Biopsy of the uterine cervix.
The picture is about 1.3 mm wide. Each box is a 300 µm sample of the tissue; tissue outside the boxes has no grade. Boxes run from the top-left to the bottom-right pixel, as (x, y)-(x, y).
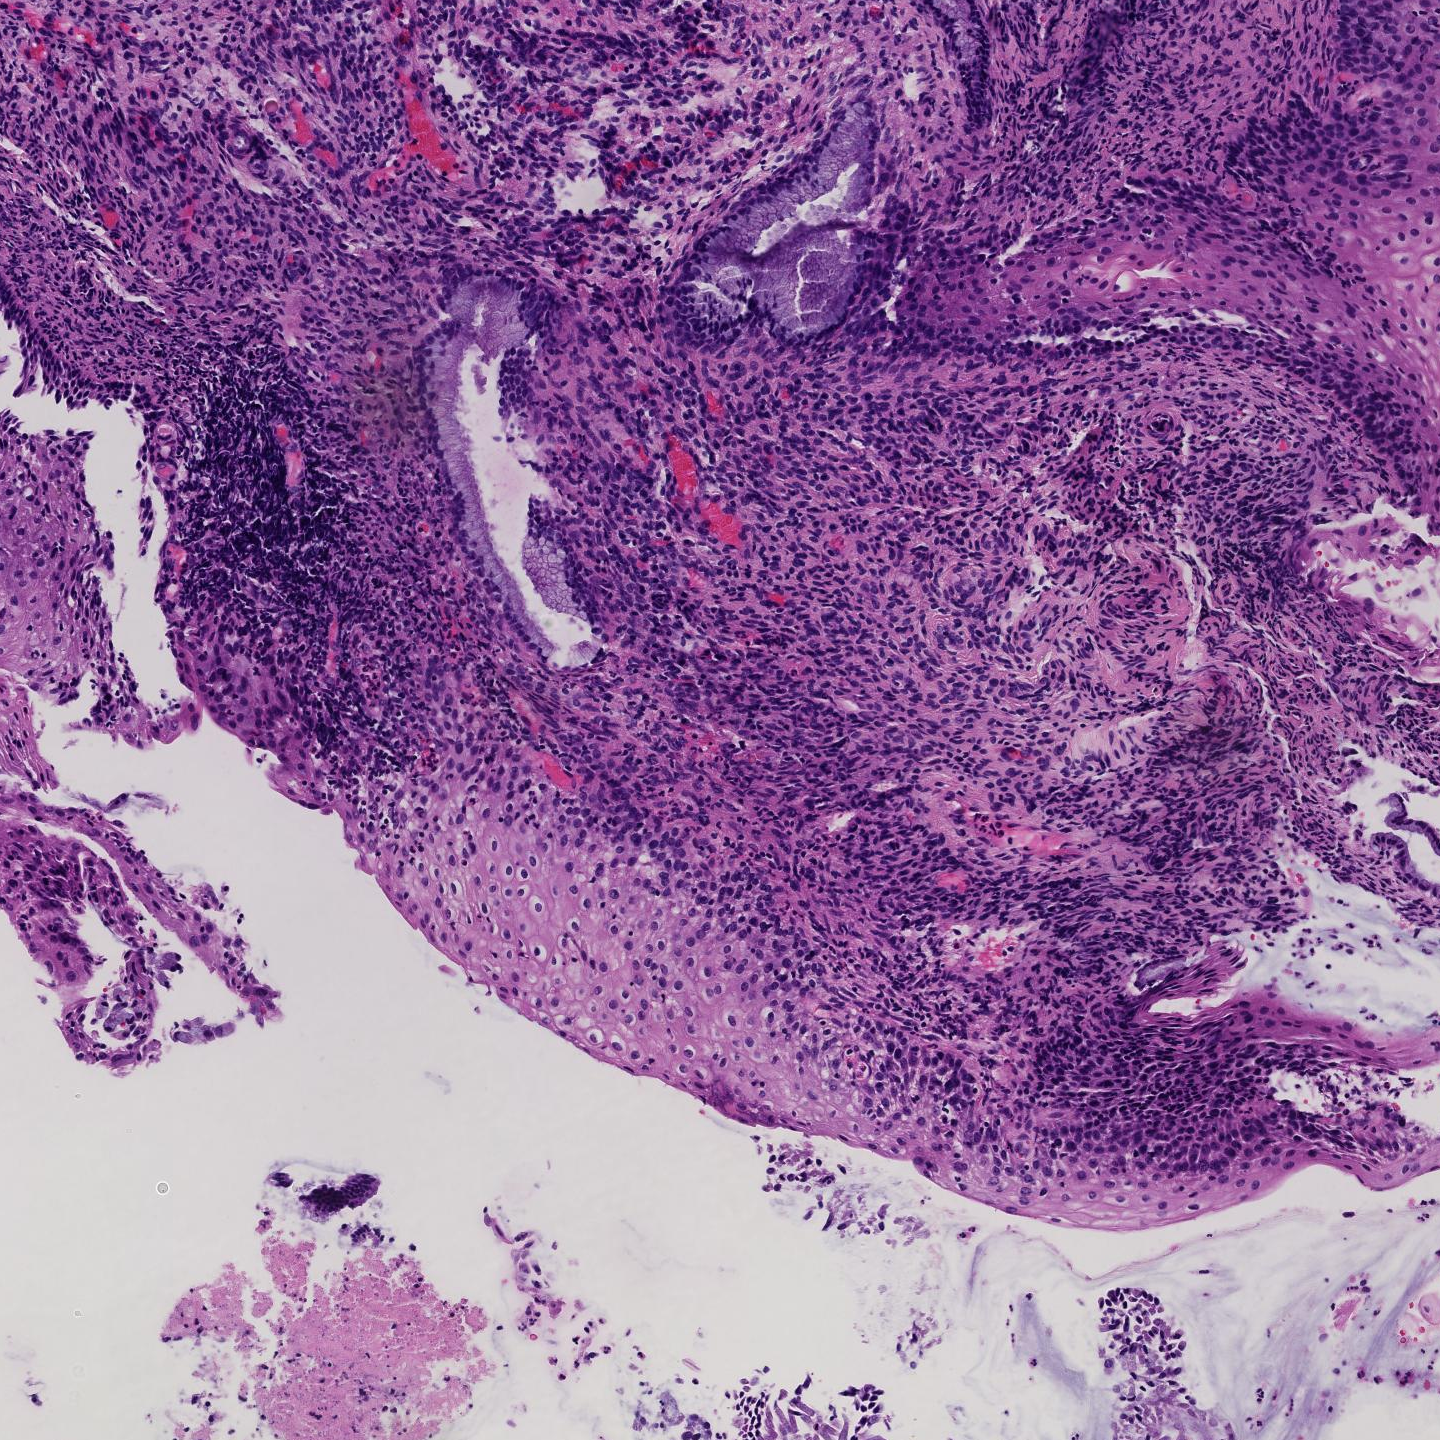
Benign (normal or subnormal): (513, 687)-(845, 1019)